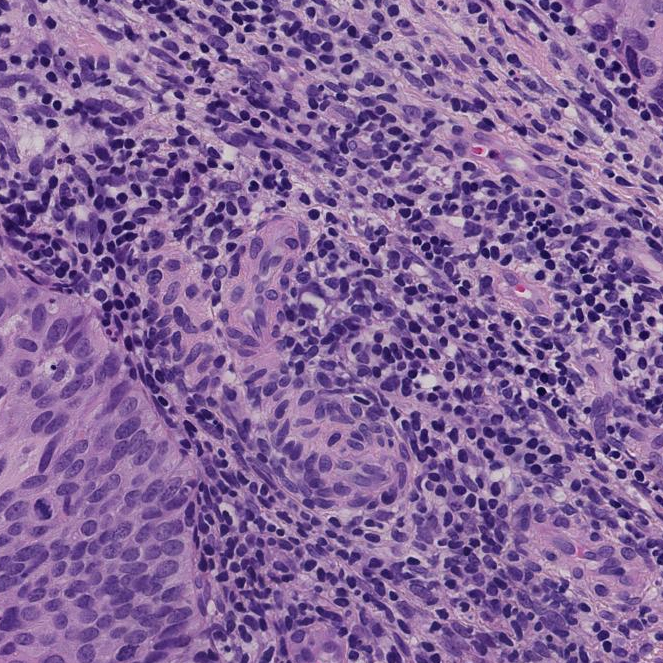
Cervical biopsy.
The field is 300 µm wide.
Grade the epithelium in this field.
Invasive squamous carcinoma.